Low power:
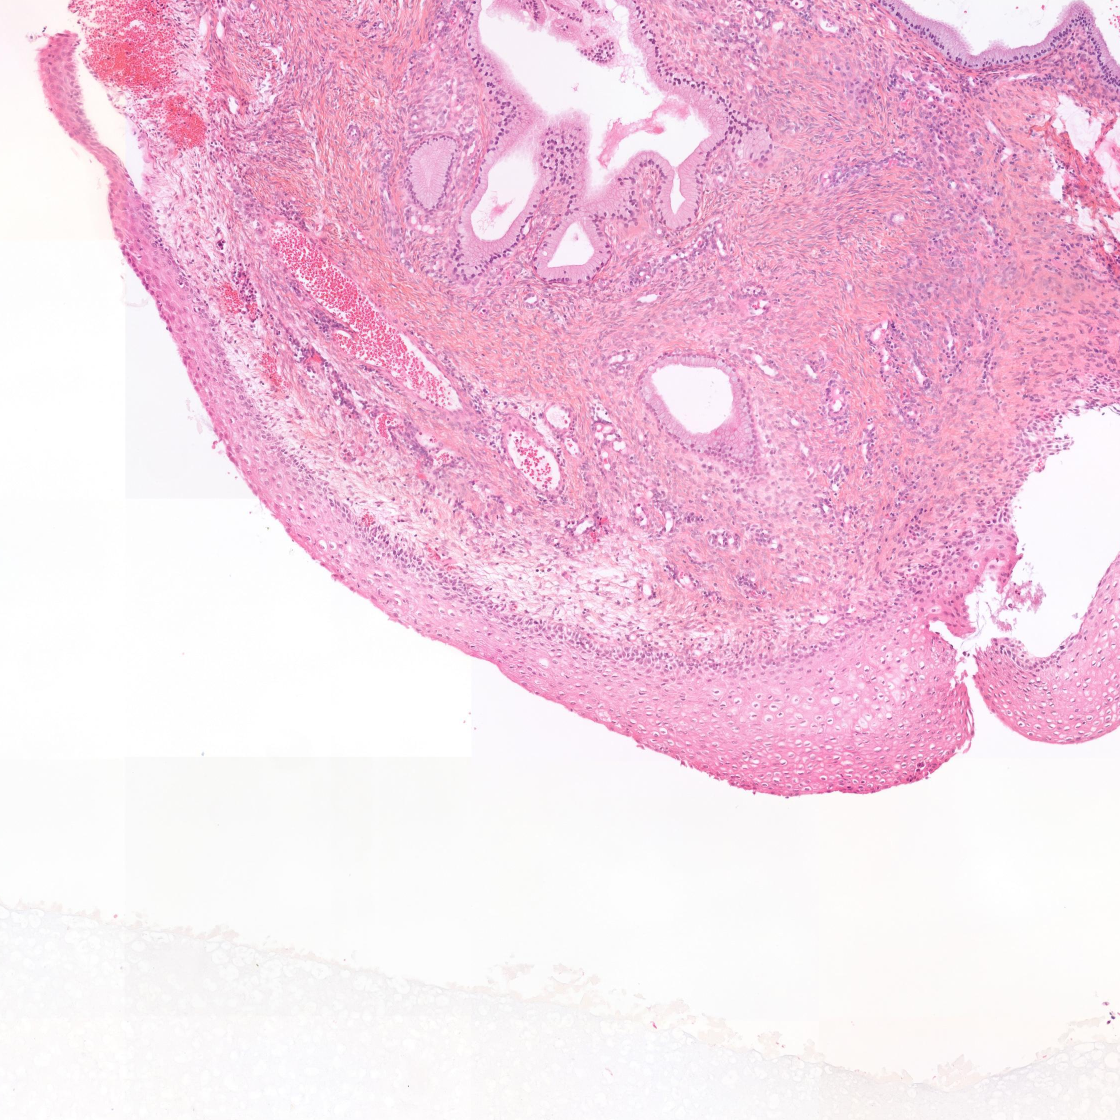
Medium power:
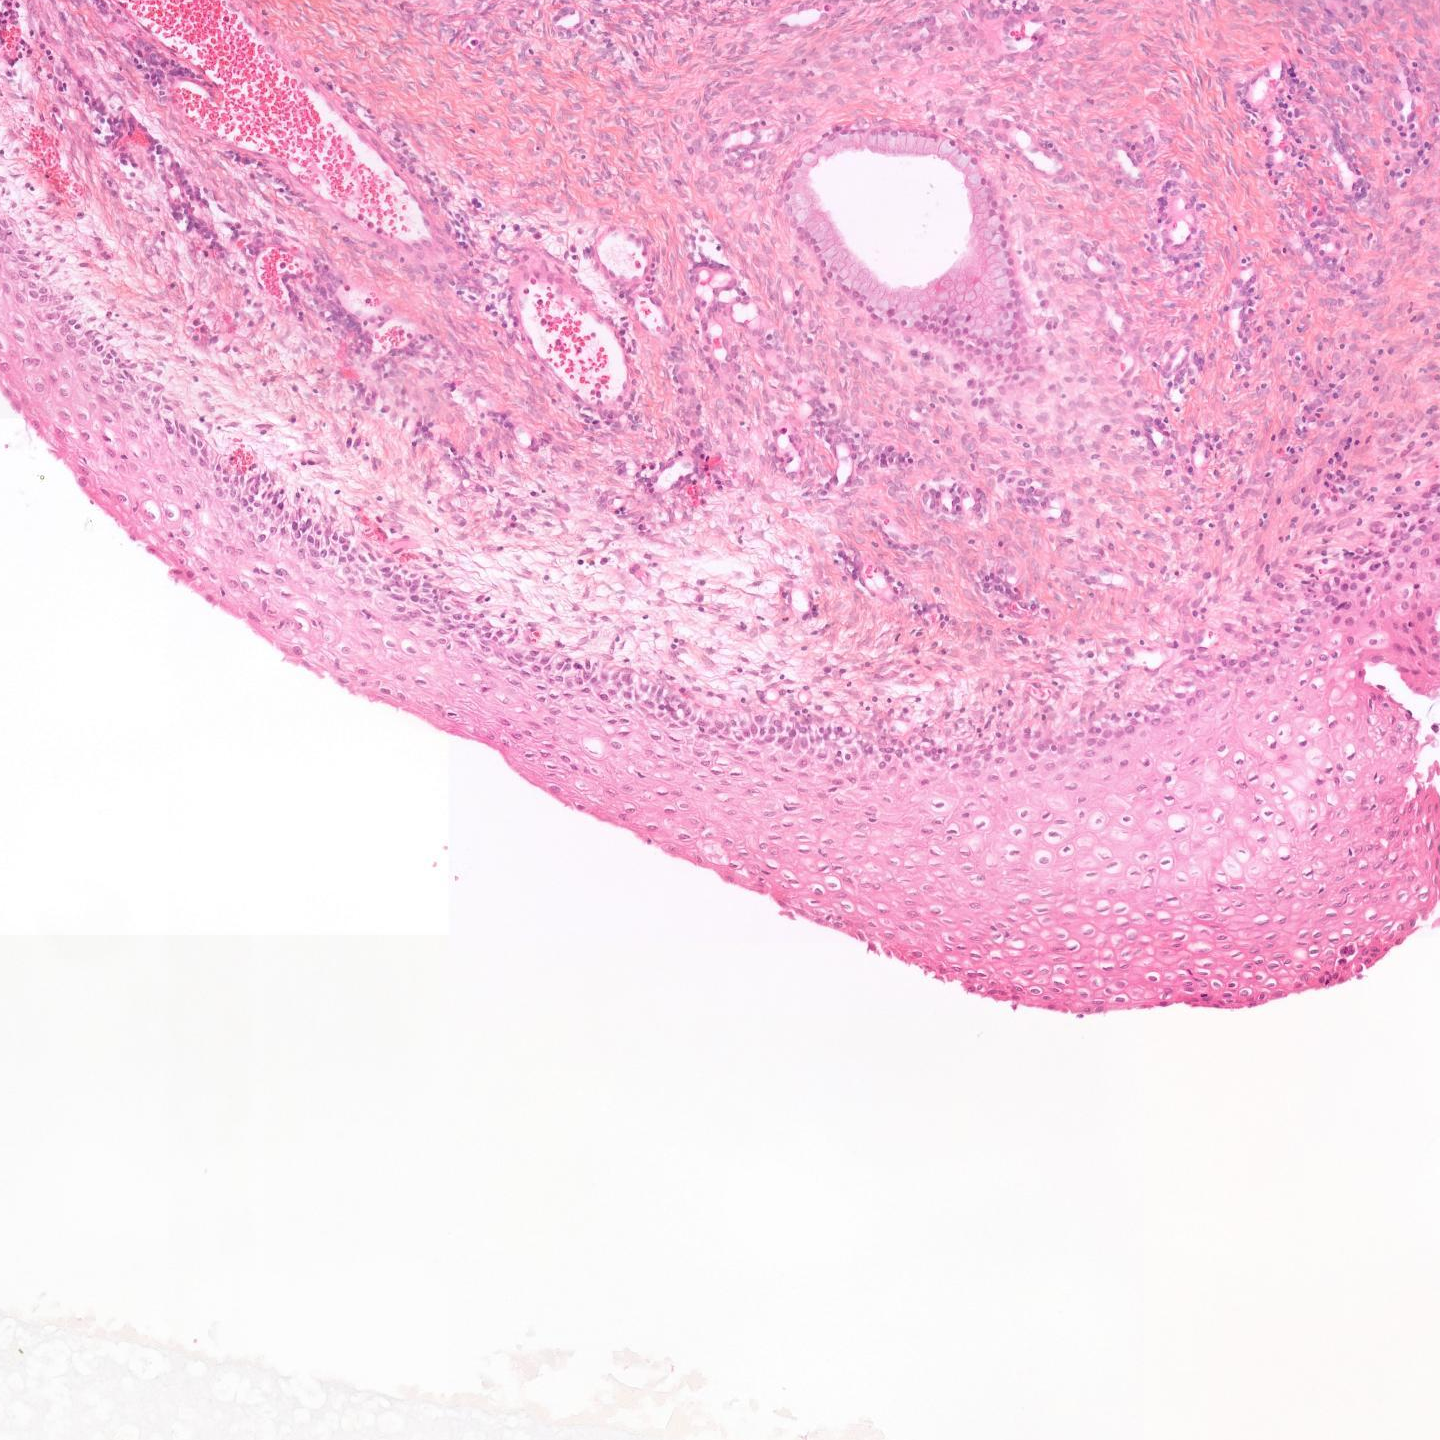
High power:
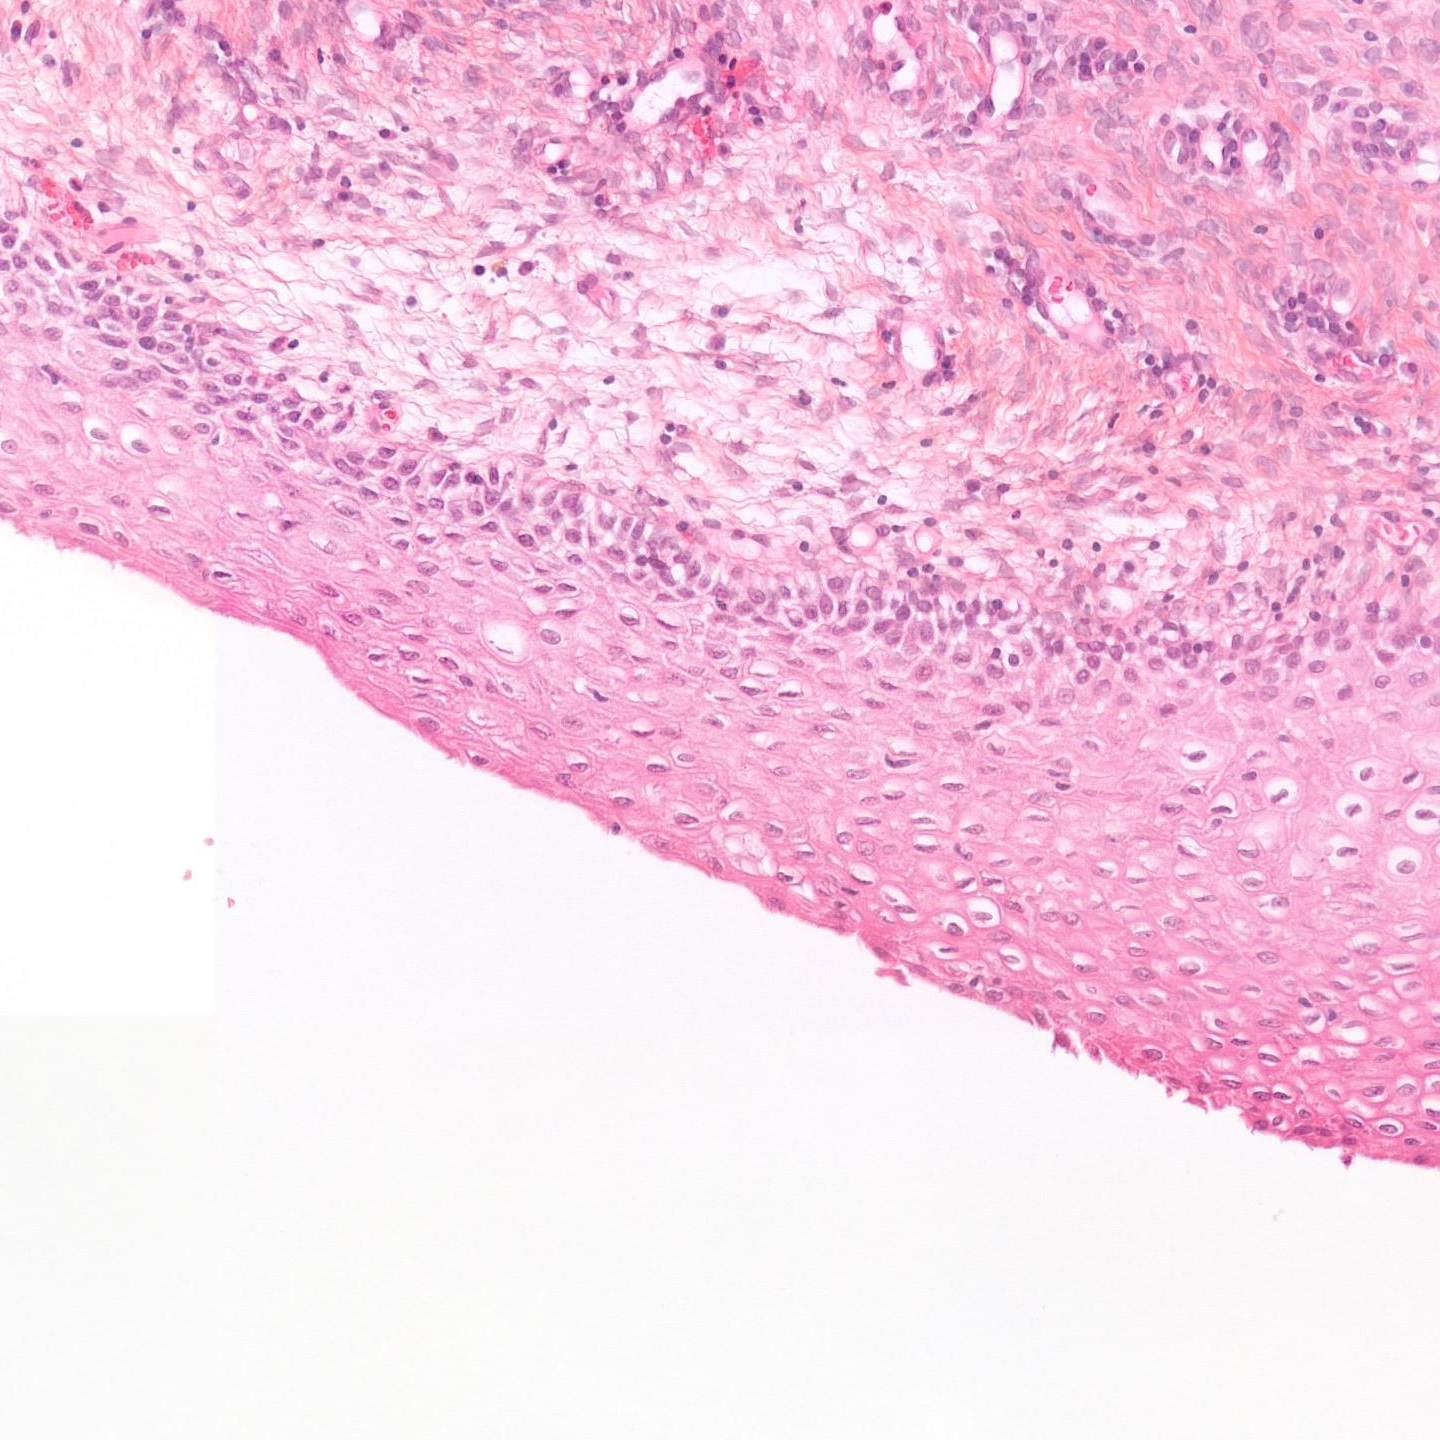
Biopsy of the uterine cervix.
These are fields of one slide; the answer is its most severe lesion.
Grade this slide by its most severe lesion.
Invasive cancer (squamous carcinoma).